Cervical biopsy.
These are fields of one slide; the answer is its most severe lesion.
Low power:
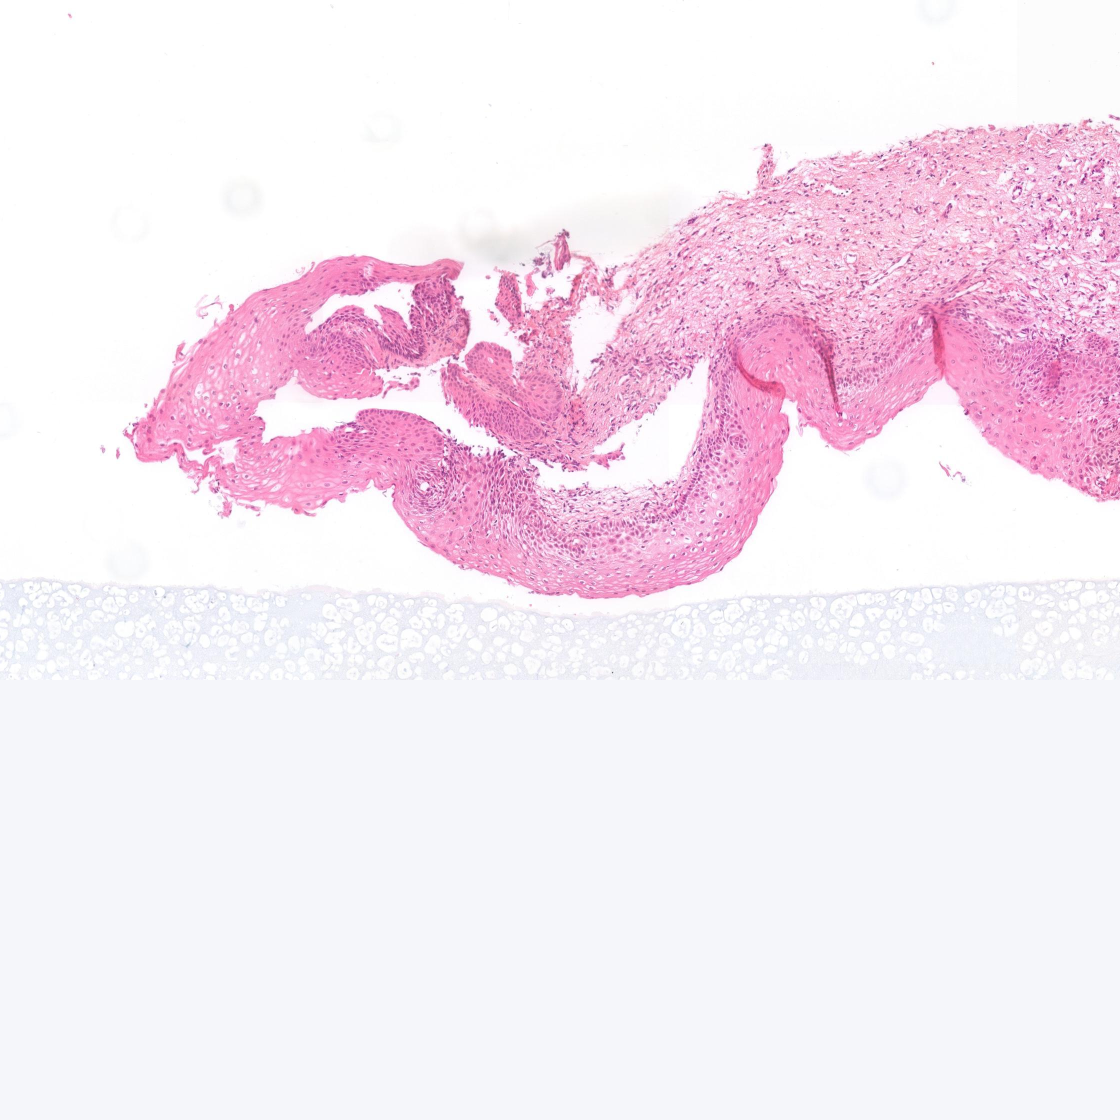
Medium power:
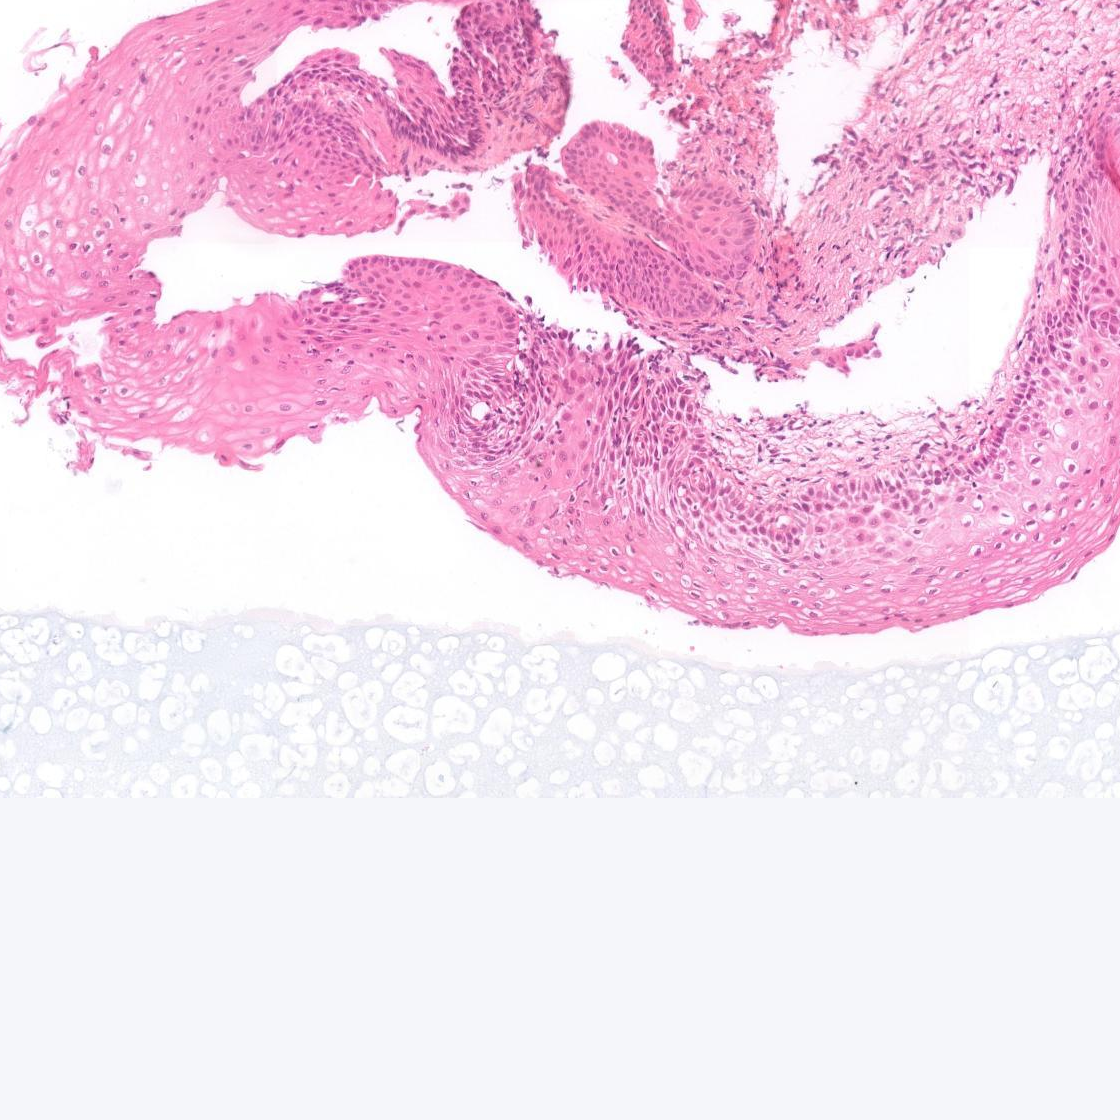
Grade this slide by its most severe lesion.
Slide grade: benign.